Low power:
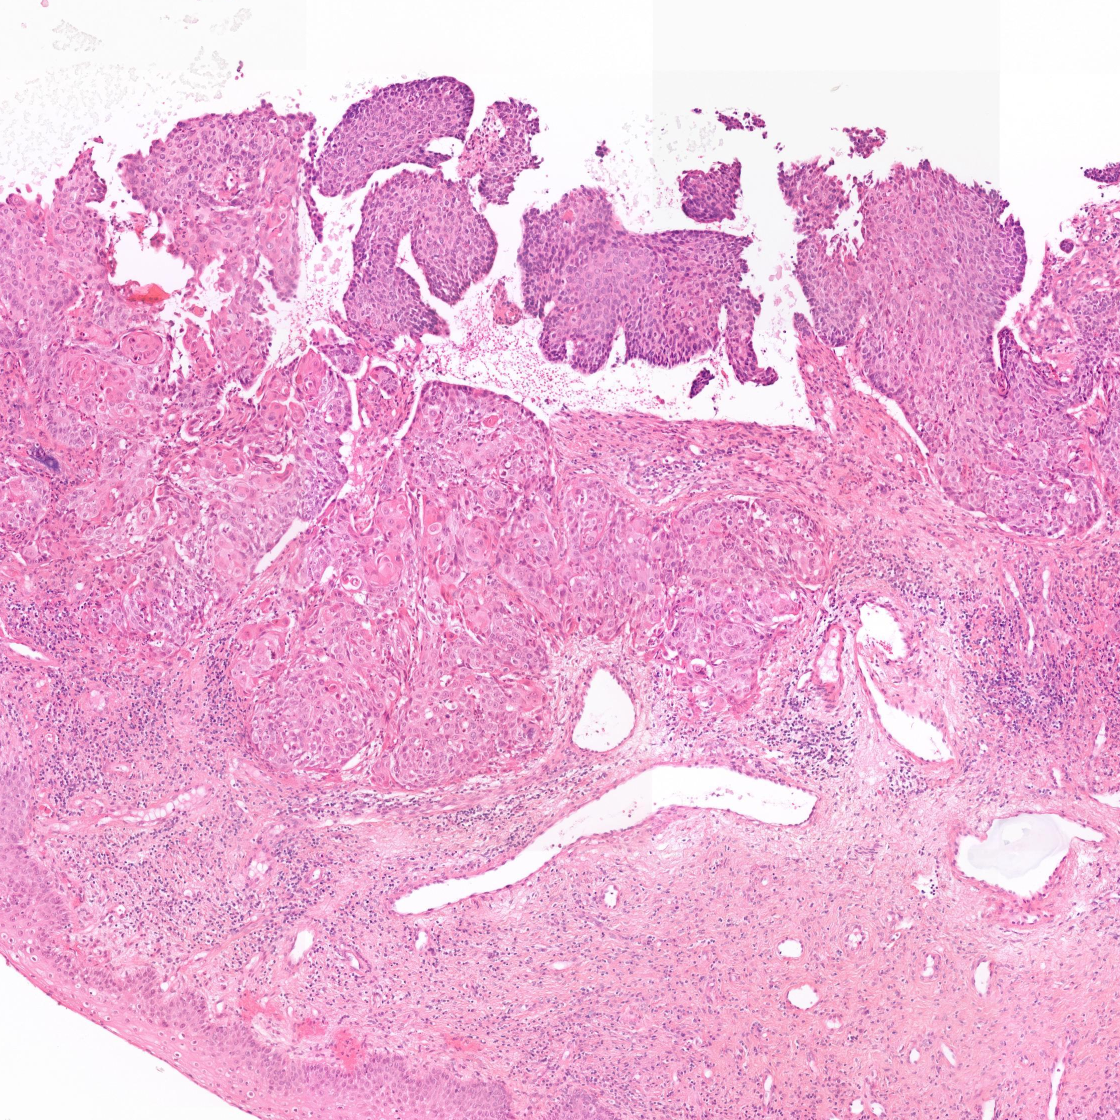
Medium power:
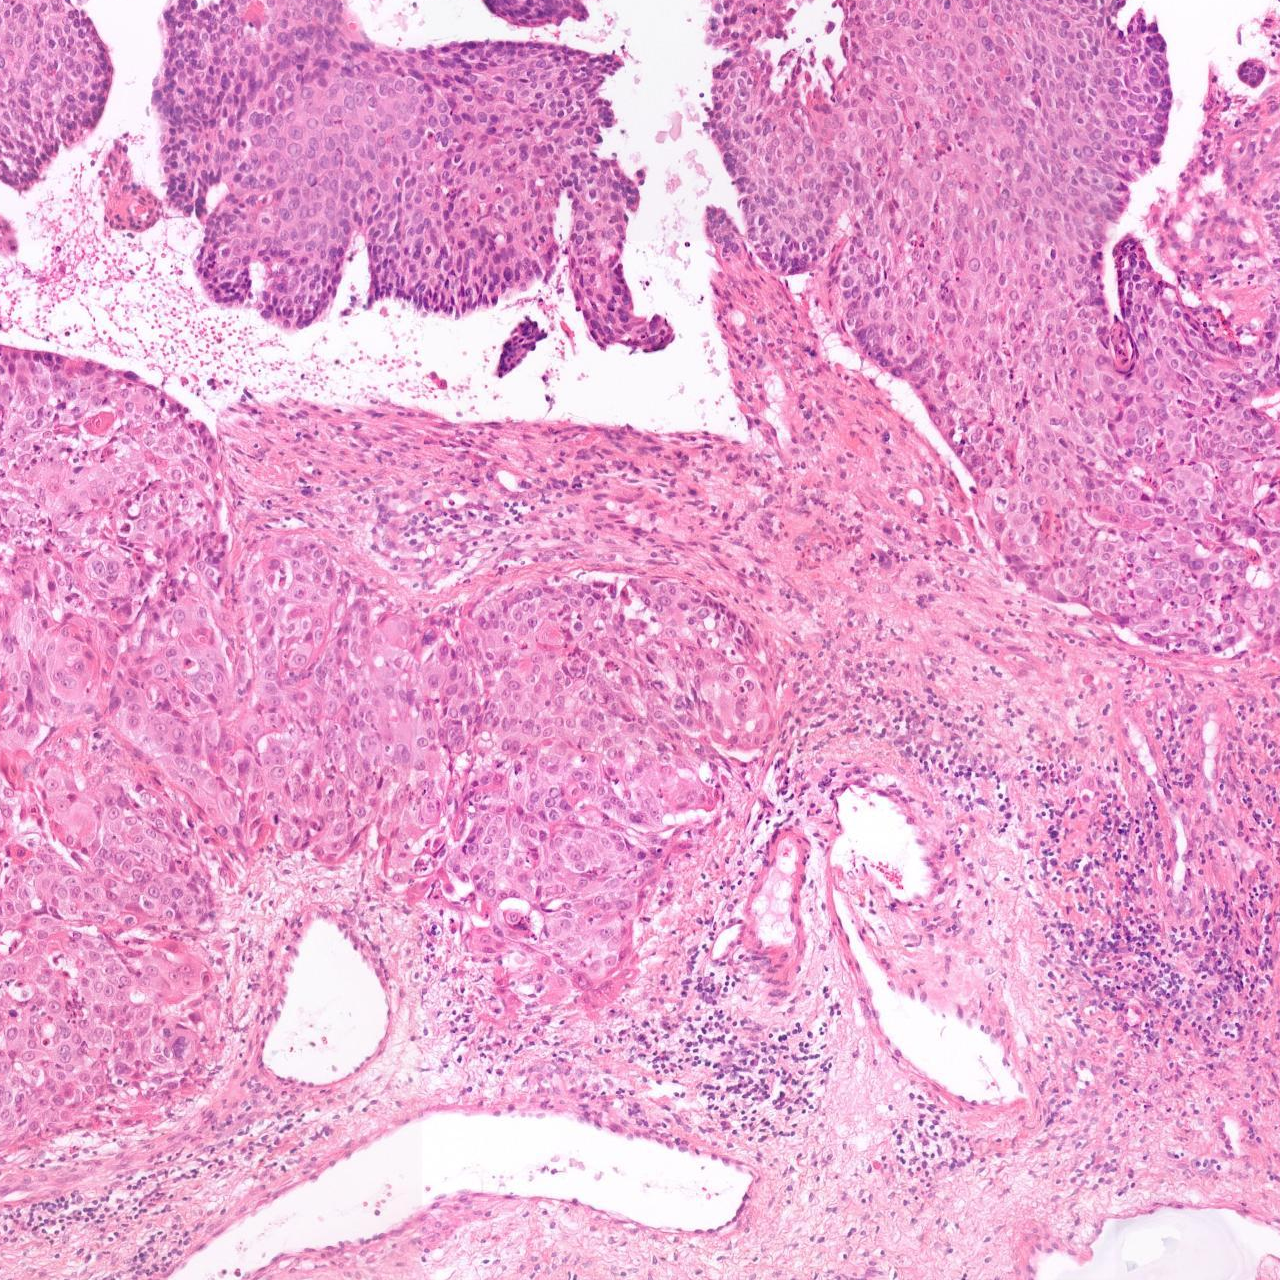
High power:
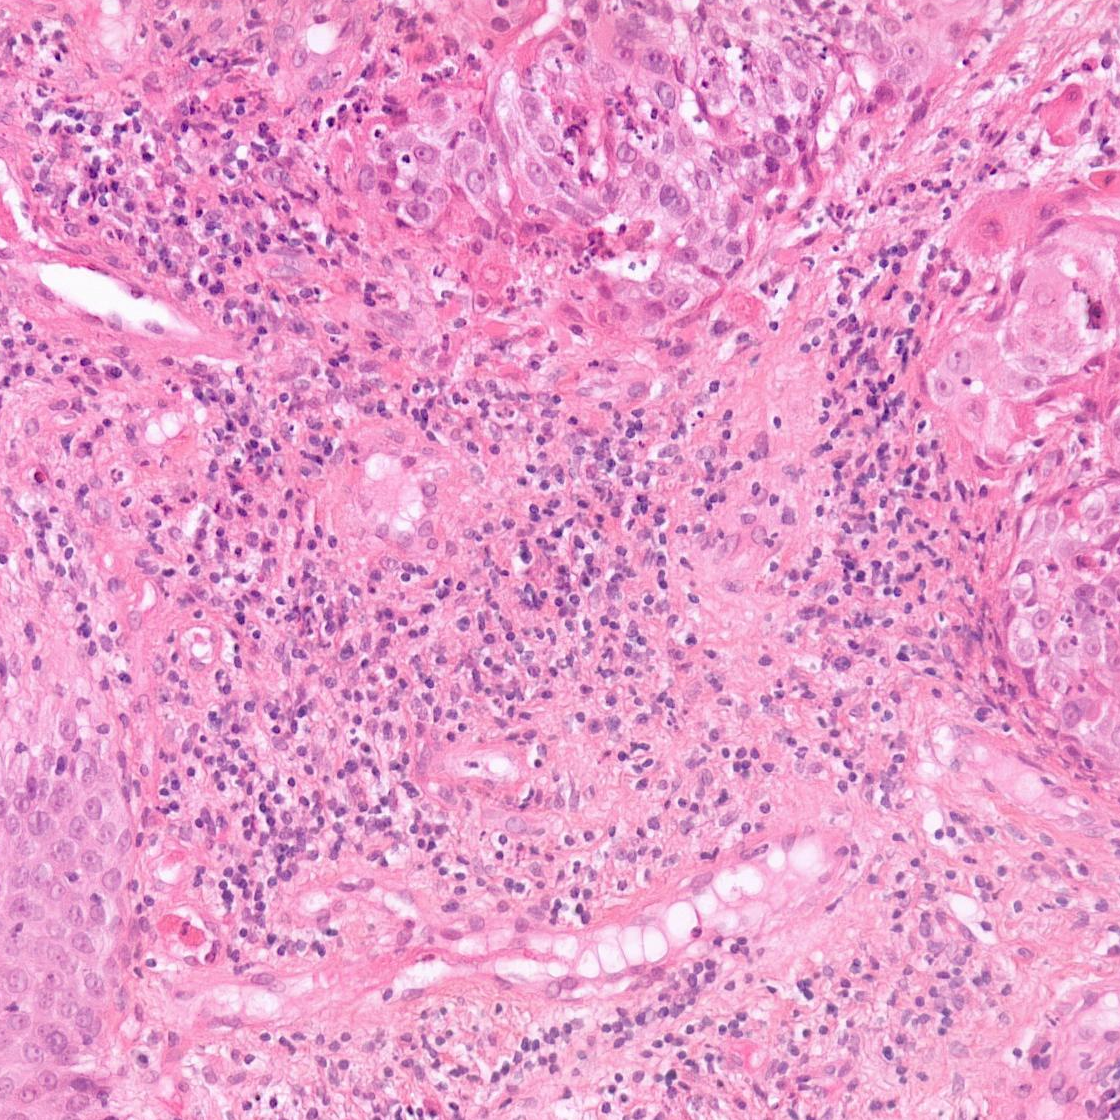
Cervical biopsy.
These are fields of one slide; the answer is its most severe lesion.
Slide grade: invasive cancer (squamous carcinoma).